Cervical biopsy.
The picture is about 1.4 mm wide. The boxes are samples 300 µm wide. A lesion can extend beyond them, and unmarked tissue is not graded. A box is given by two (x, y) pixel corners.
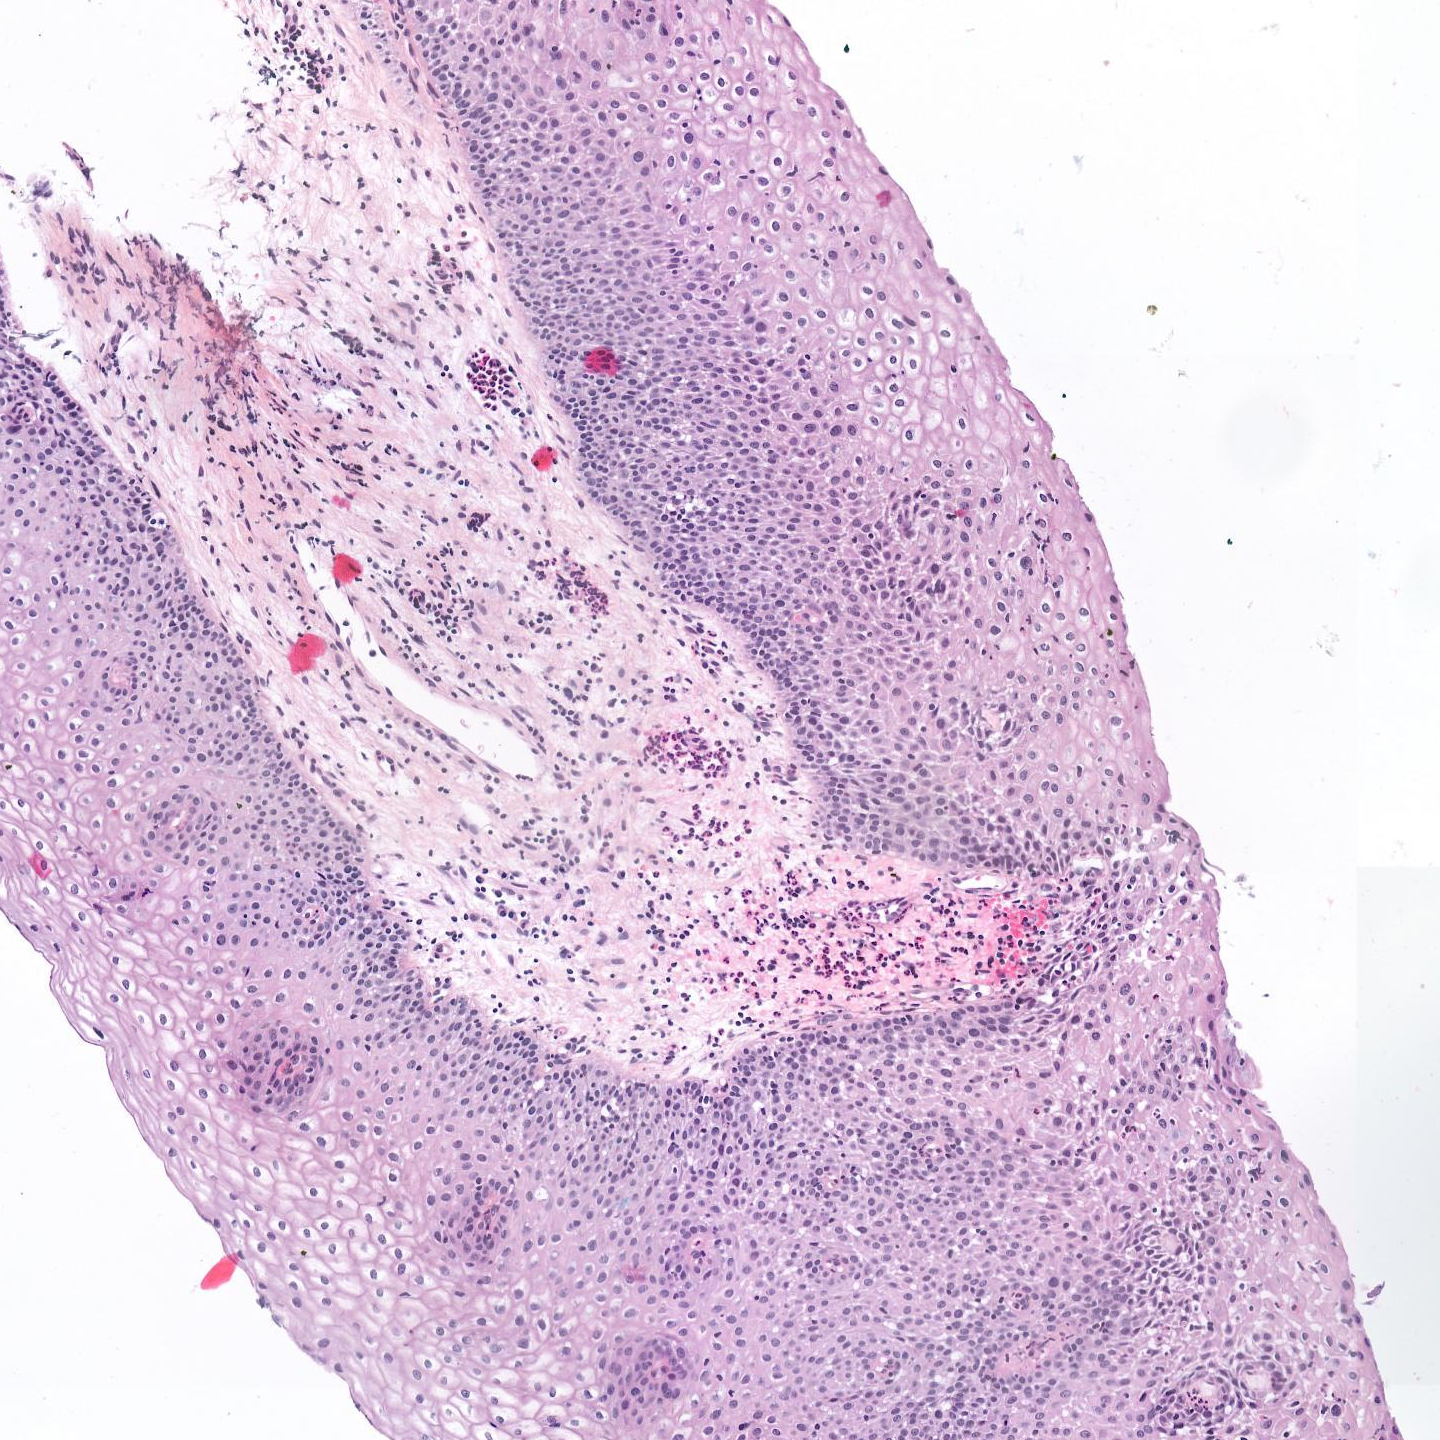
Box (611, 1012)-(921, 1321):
Benign.
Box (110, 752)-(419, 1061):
Benign.
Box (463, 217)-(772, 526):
Benign.